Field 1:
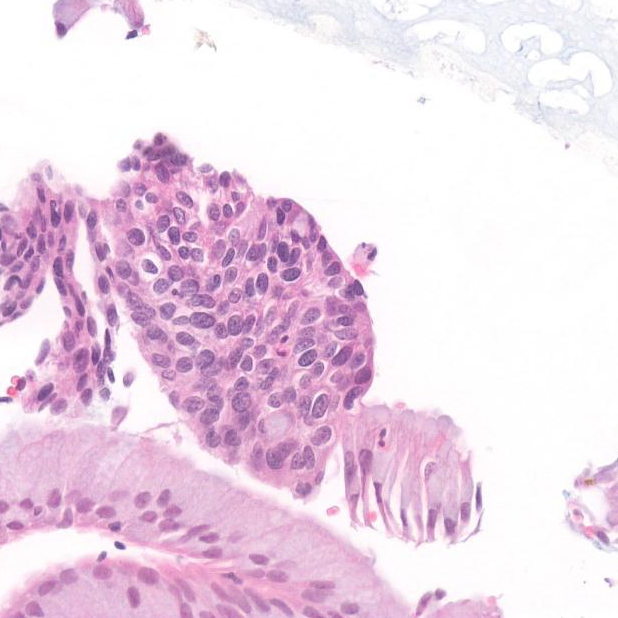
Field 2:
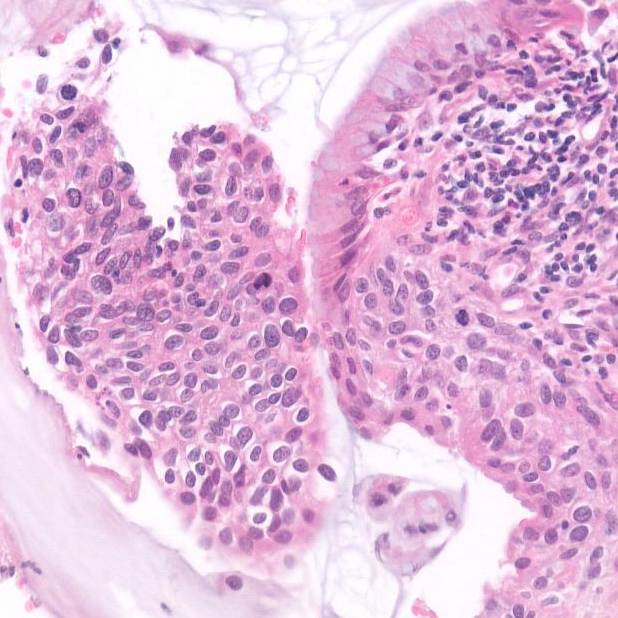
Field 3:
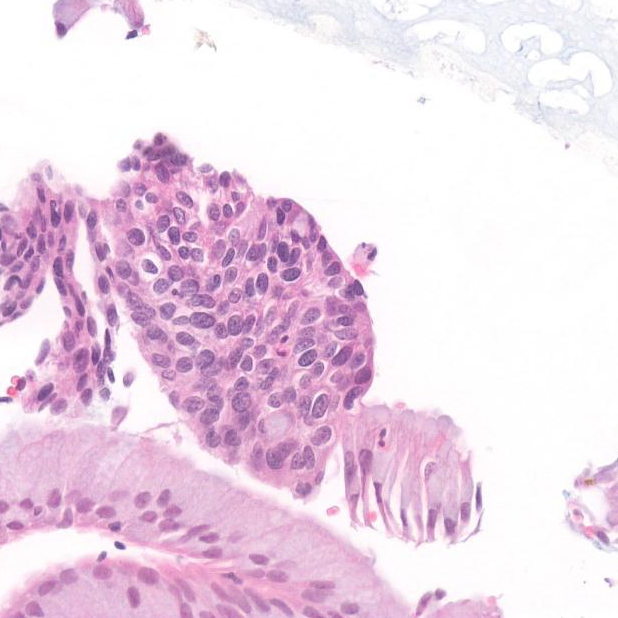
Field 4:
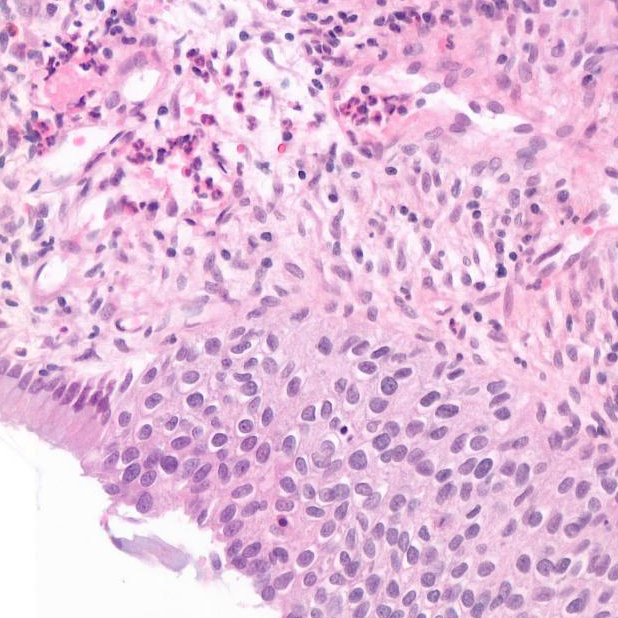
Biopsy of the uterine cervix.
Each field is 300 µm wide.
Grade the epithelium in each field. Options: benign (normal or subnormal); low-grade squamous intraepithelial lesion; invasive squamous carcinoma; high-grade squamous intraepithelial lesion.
Field 1: high-grade squamous intraepithelial lesion.
Field 2: high-grade squamous intraepithelial lesion.
Field 3: high-grade squamous intraepithelial lesion.
Field 4: high-grade squamous intraepithelial lesion.